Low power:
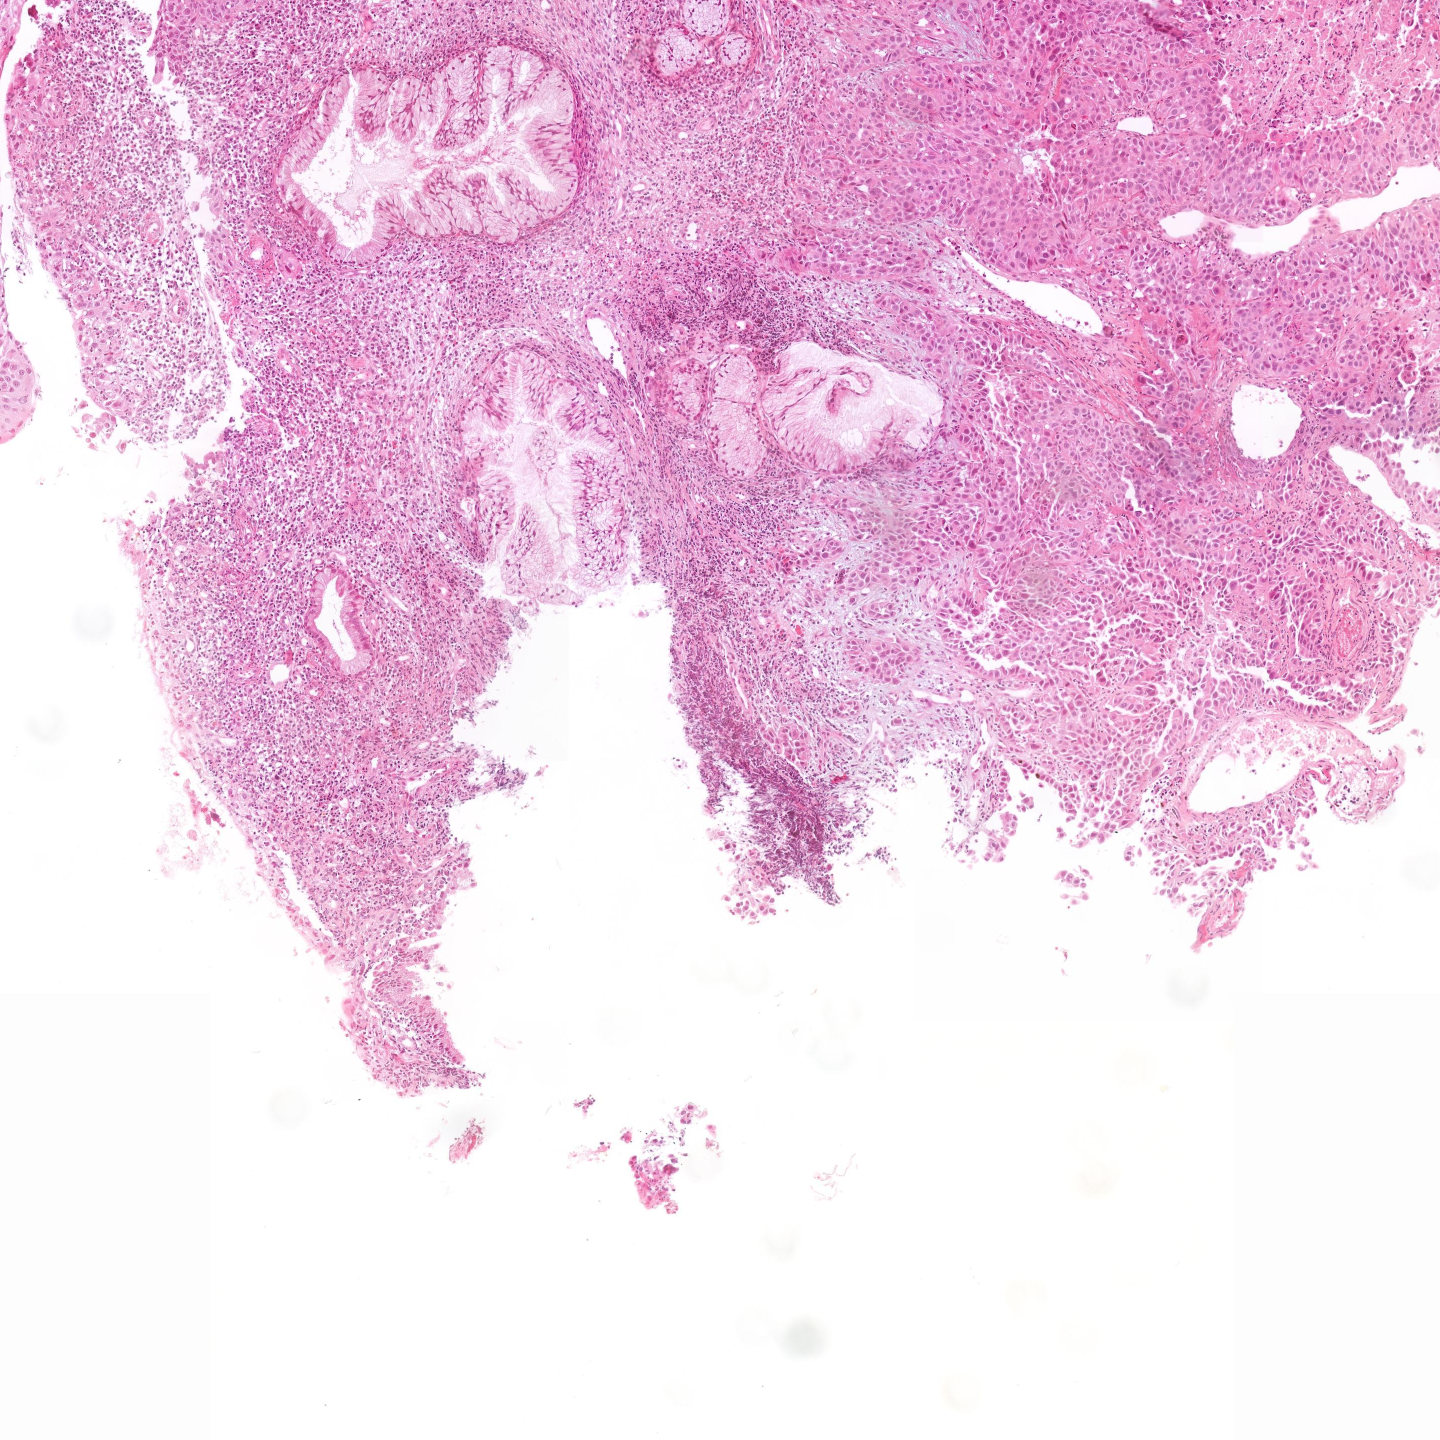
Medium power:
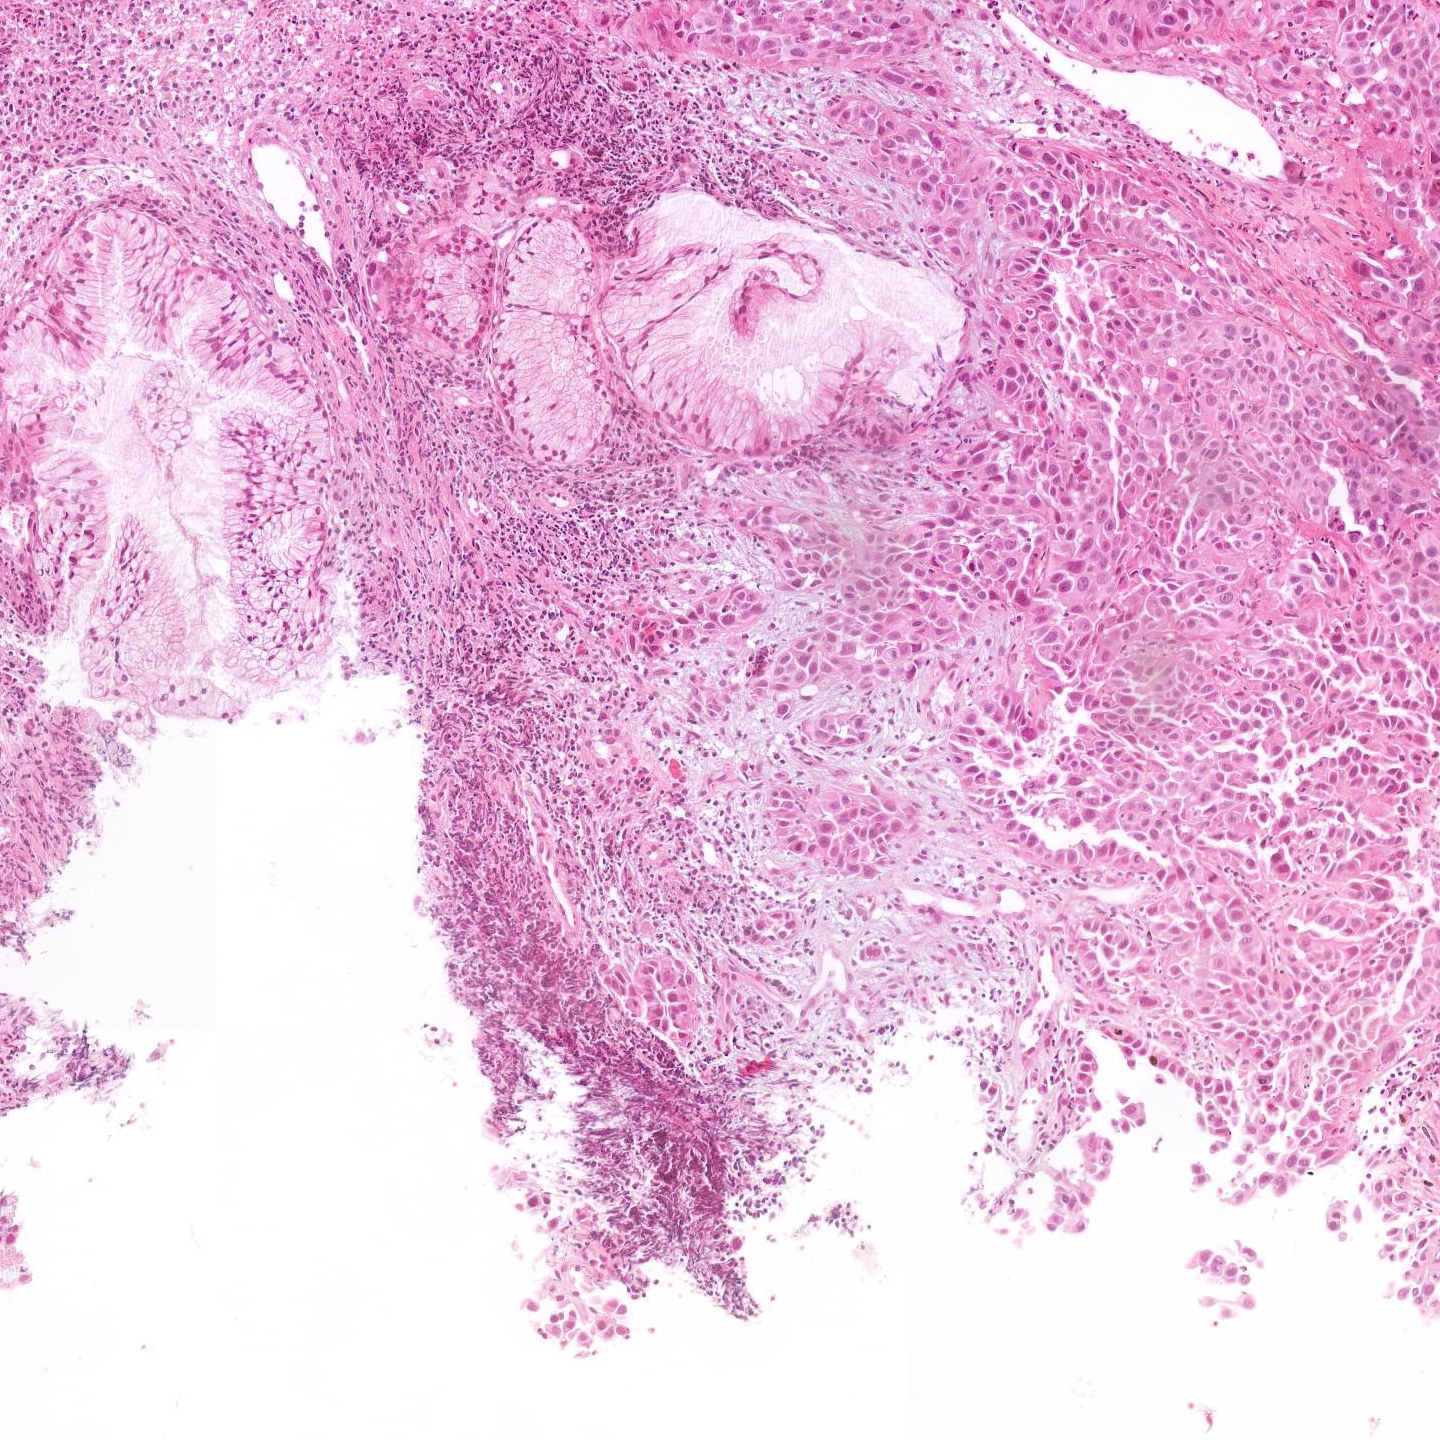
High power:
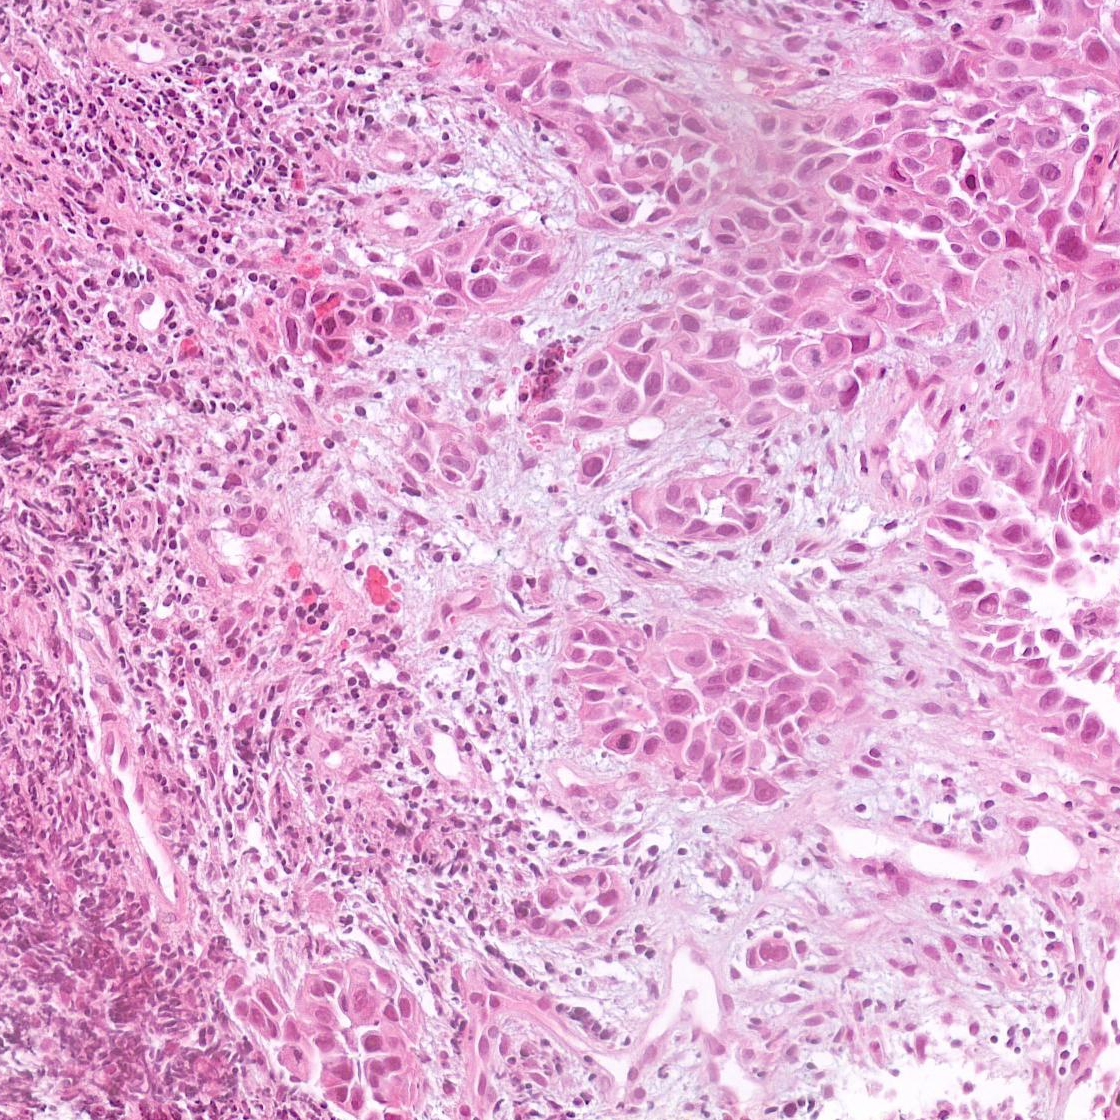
Cervical biopsy.
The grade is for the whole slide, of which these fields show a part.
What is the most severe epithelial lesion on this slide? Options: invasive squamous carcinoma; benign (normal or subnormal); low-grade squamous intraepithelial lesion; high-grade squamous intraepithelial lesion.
Invasive squamous carcinoma.